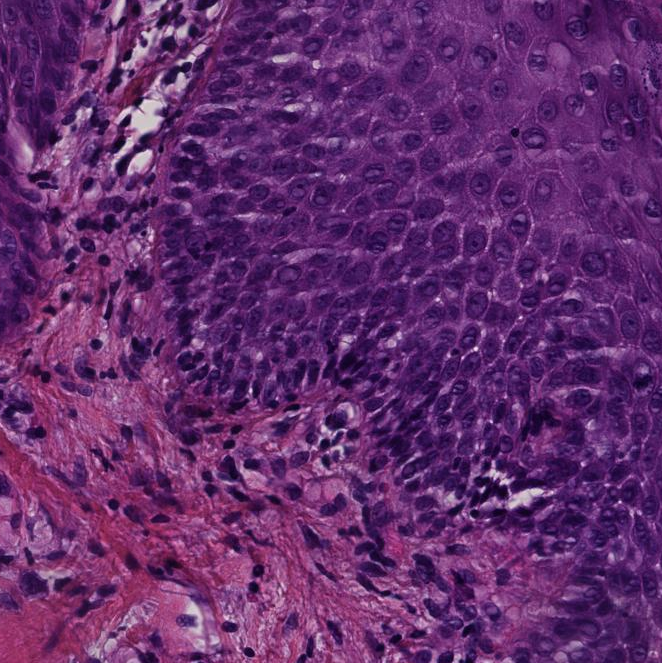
Biopsy of the uterine cervix.
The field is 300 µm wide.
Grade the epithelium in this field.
High-grade squamous intraepithelial lesion.